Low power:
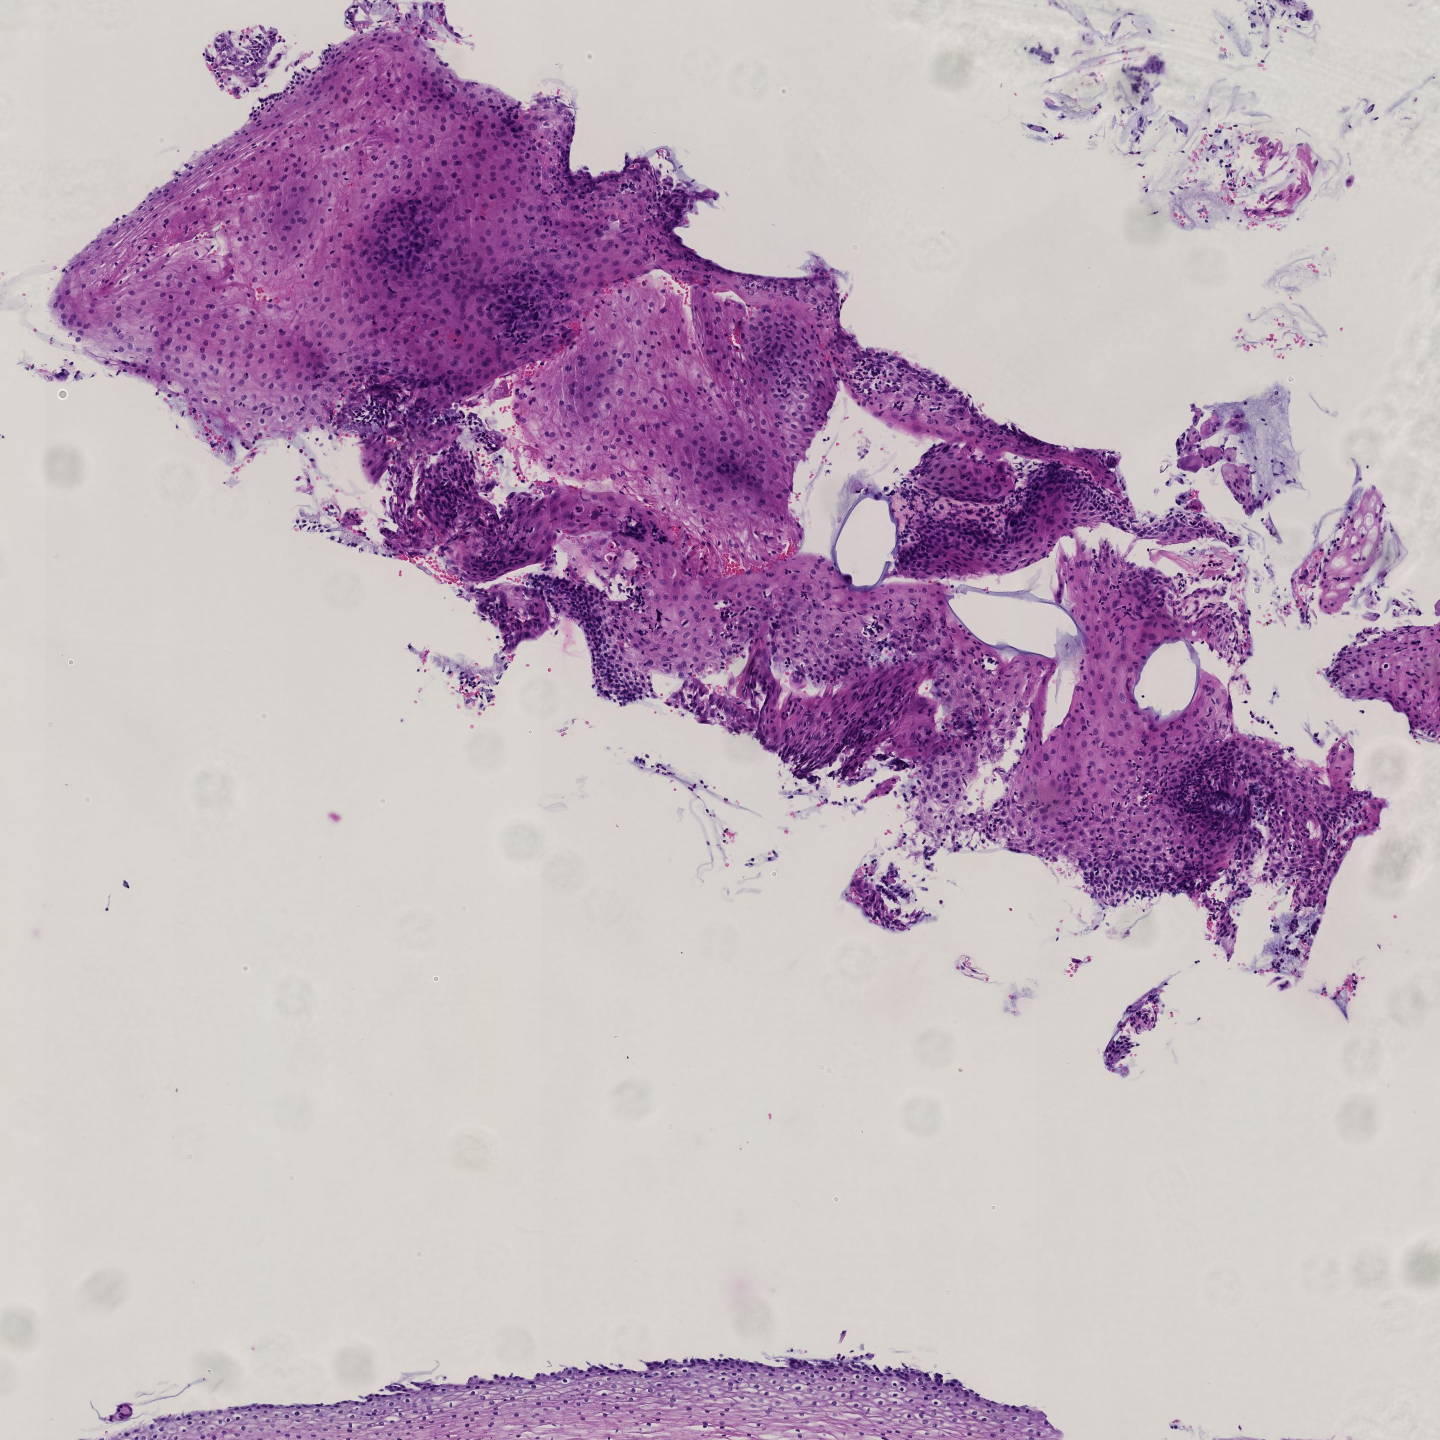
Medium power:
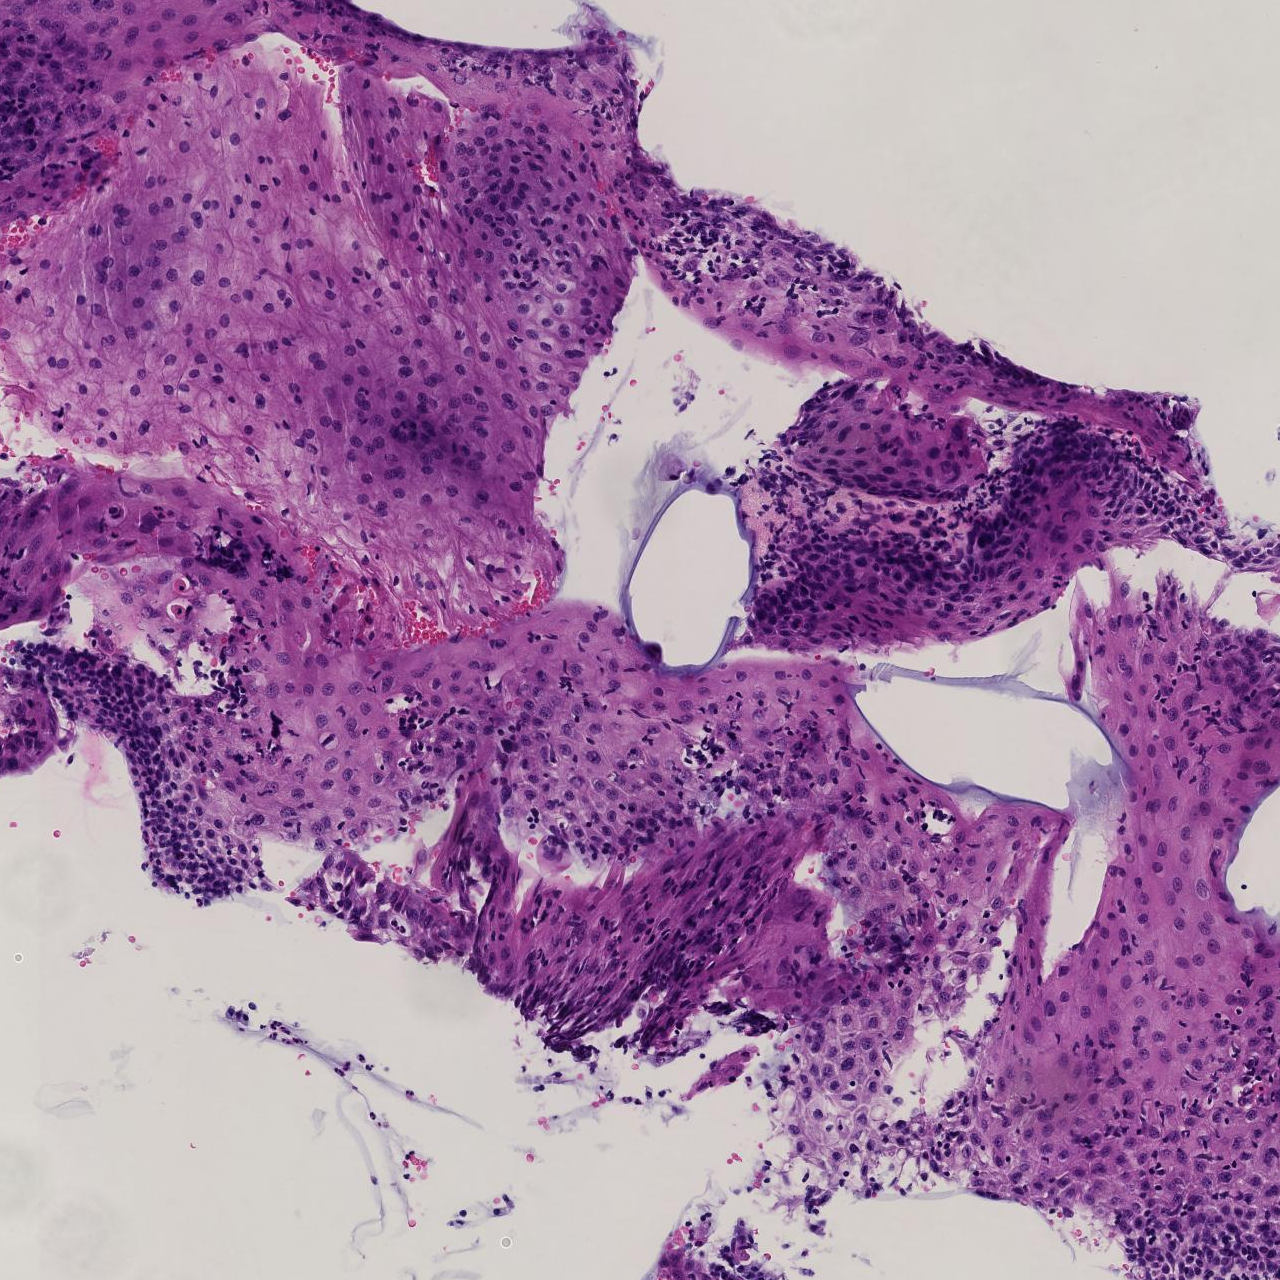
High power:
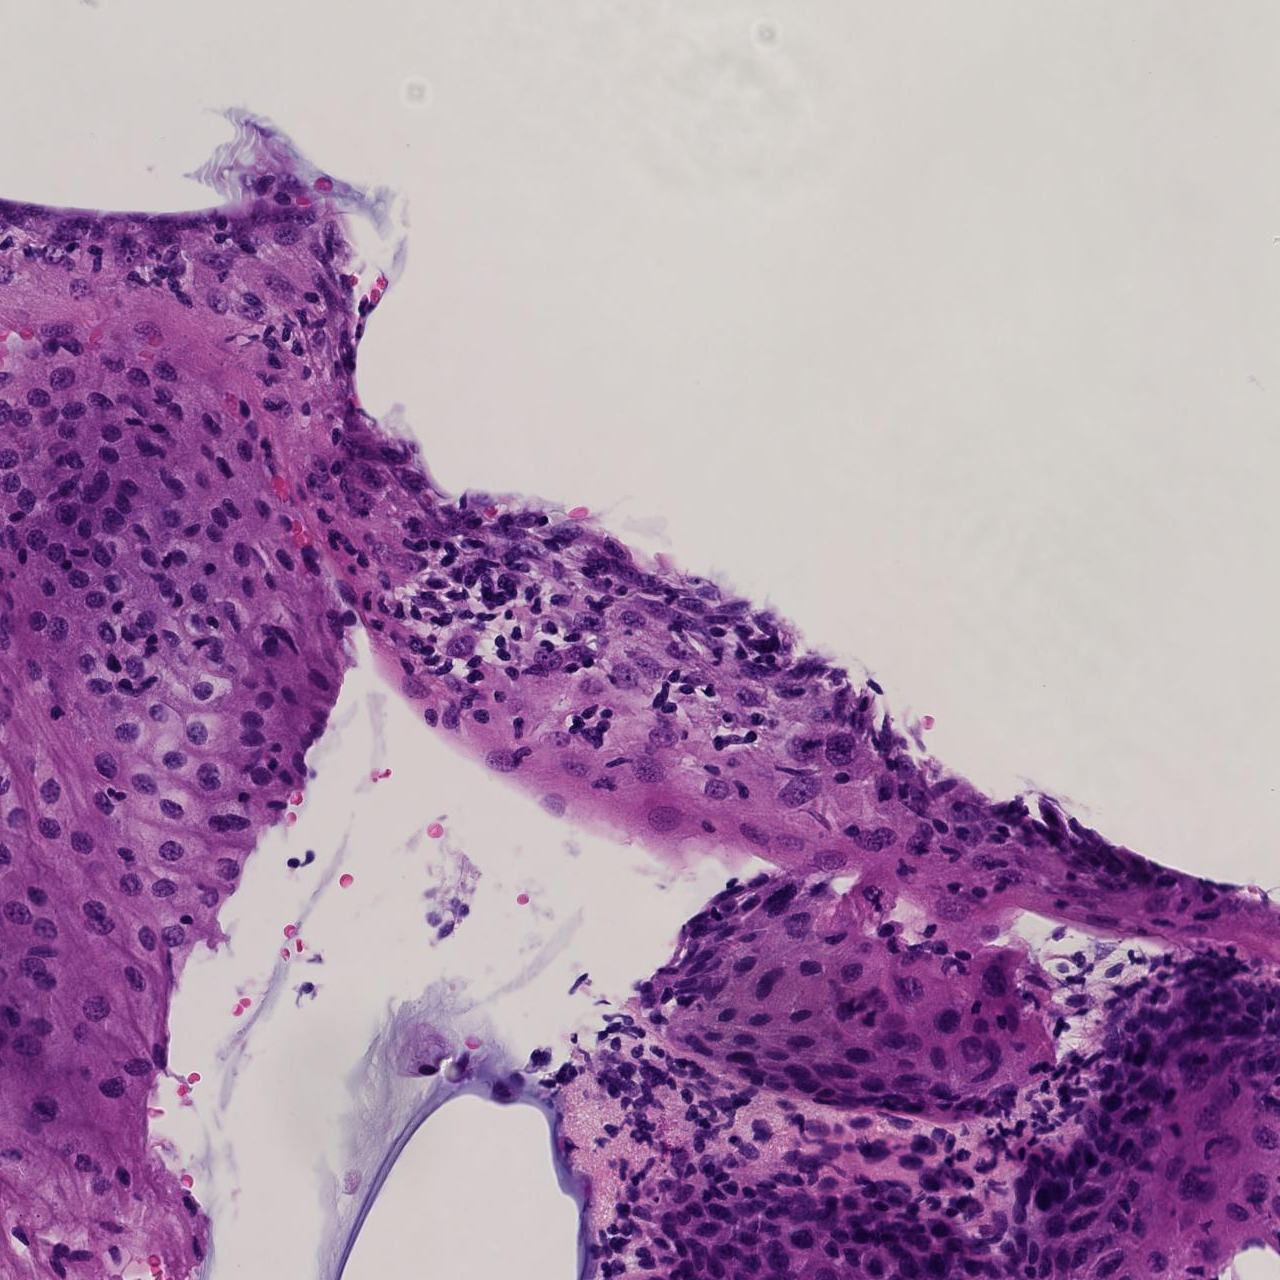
Biopsy of the uterine cervix.
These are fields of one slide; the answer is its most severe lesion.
Benign (normal or subnormal).